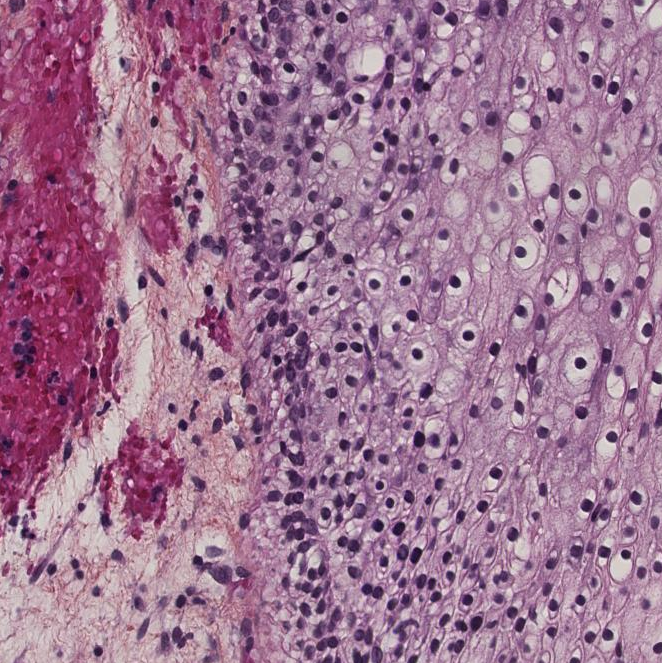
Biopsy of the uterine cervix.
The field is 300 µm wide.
Benign (normal or subnormal).